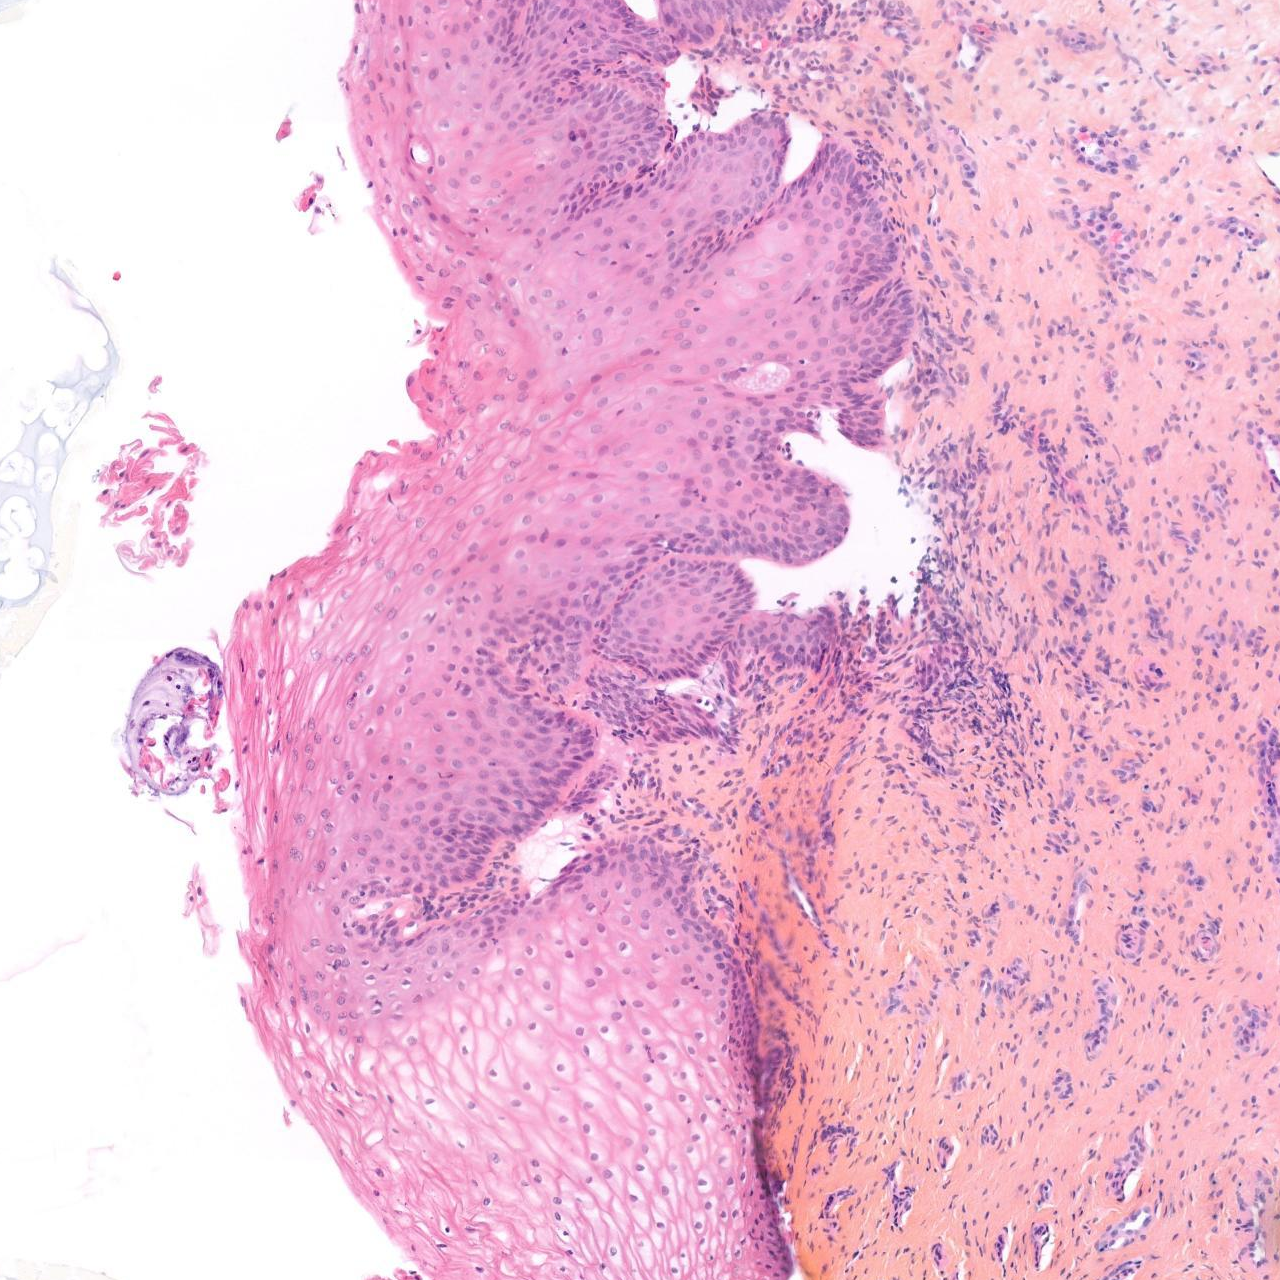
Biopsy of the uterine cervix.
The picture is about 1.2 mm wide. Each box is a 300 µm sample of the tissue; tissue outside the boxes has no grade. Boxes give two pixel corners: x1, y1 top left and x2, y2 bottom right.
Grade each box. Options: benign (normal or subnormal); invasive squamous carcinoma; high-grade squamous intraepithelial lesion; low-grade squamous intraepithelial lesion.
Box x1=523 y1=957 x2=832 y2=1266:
Benign (normal or subnormal).
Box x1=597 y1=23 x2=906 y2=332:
Benign (normal or subnormal).
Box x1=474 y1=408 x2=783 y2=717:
Benign (normal or subnormal).